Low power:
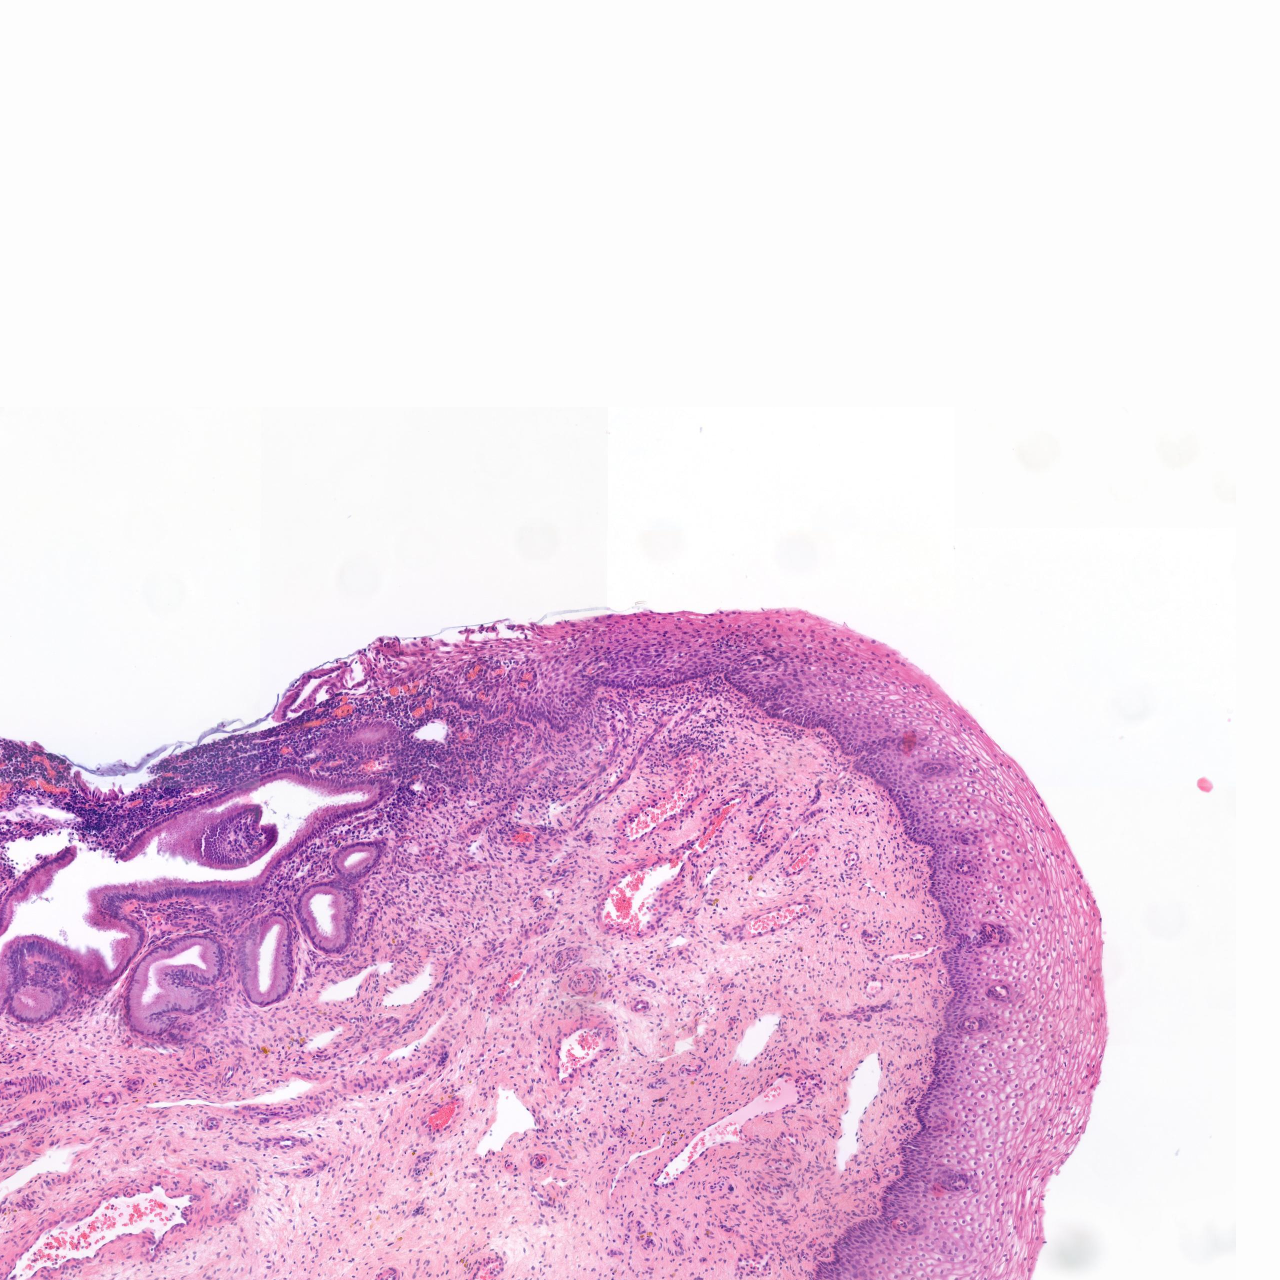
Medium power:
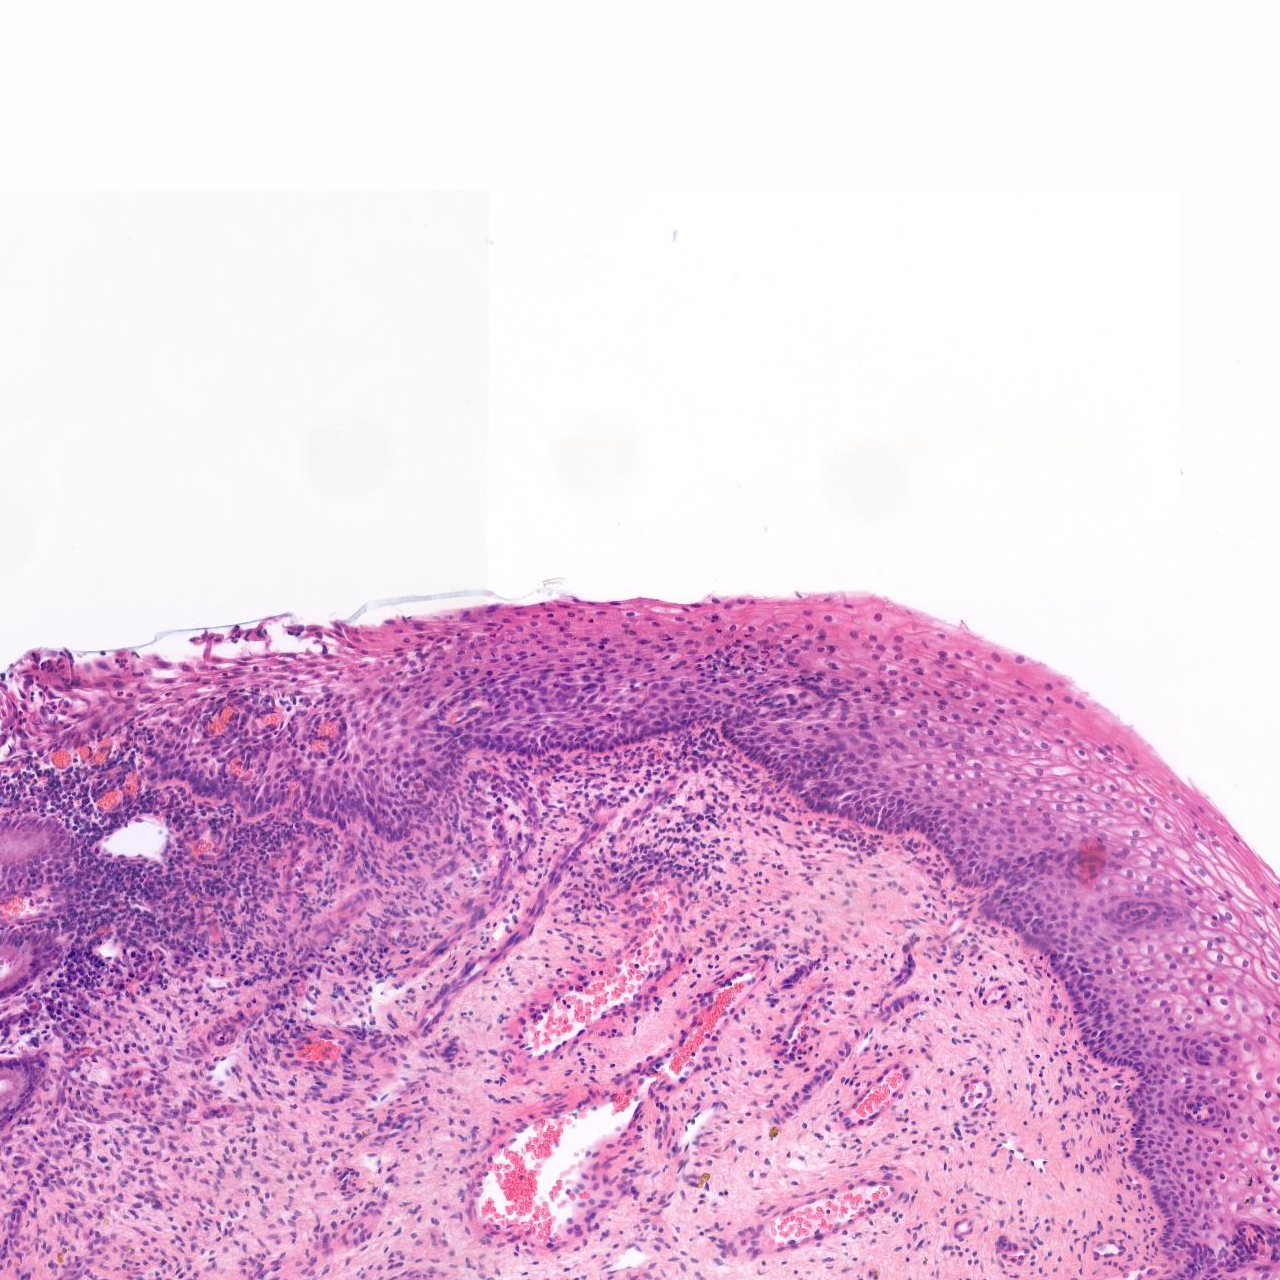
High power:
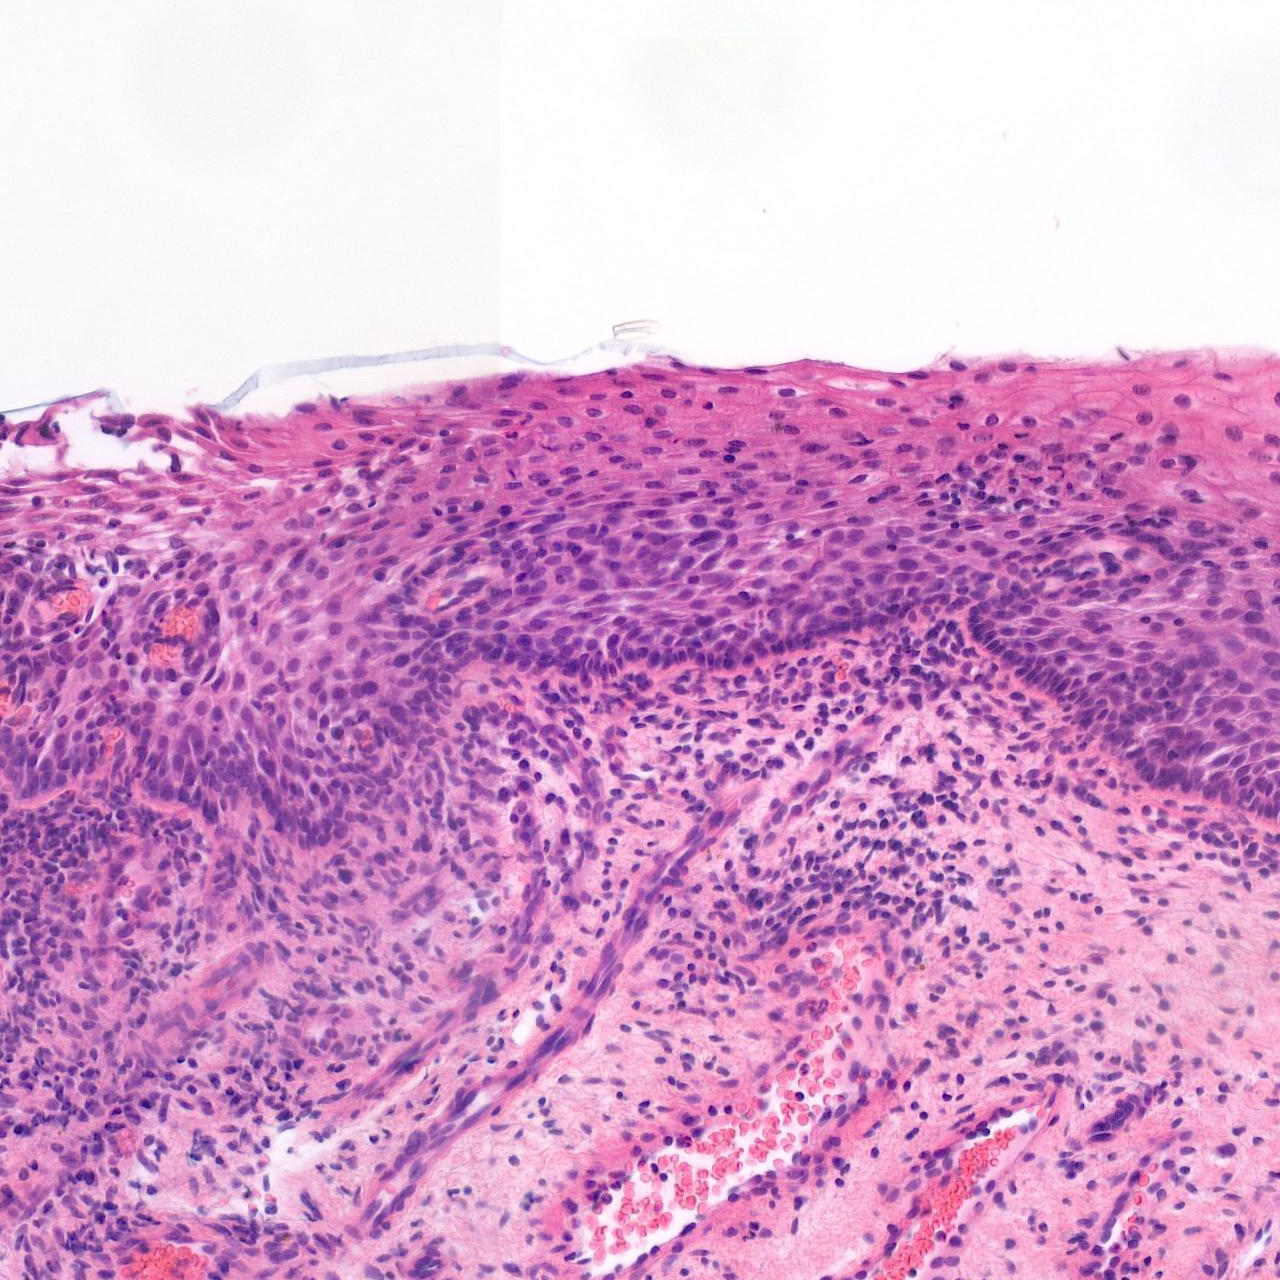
Biopsy of the uterine cervix.
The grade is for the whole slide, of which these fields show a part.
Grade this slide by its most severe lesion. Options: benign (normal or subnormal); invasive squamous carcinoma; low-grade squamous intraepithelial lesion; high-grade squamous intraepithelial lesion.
Benign (normal or subnormal).